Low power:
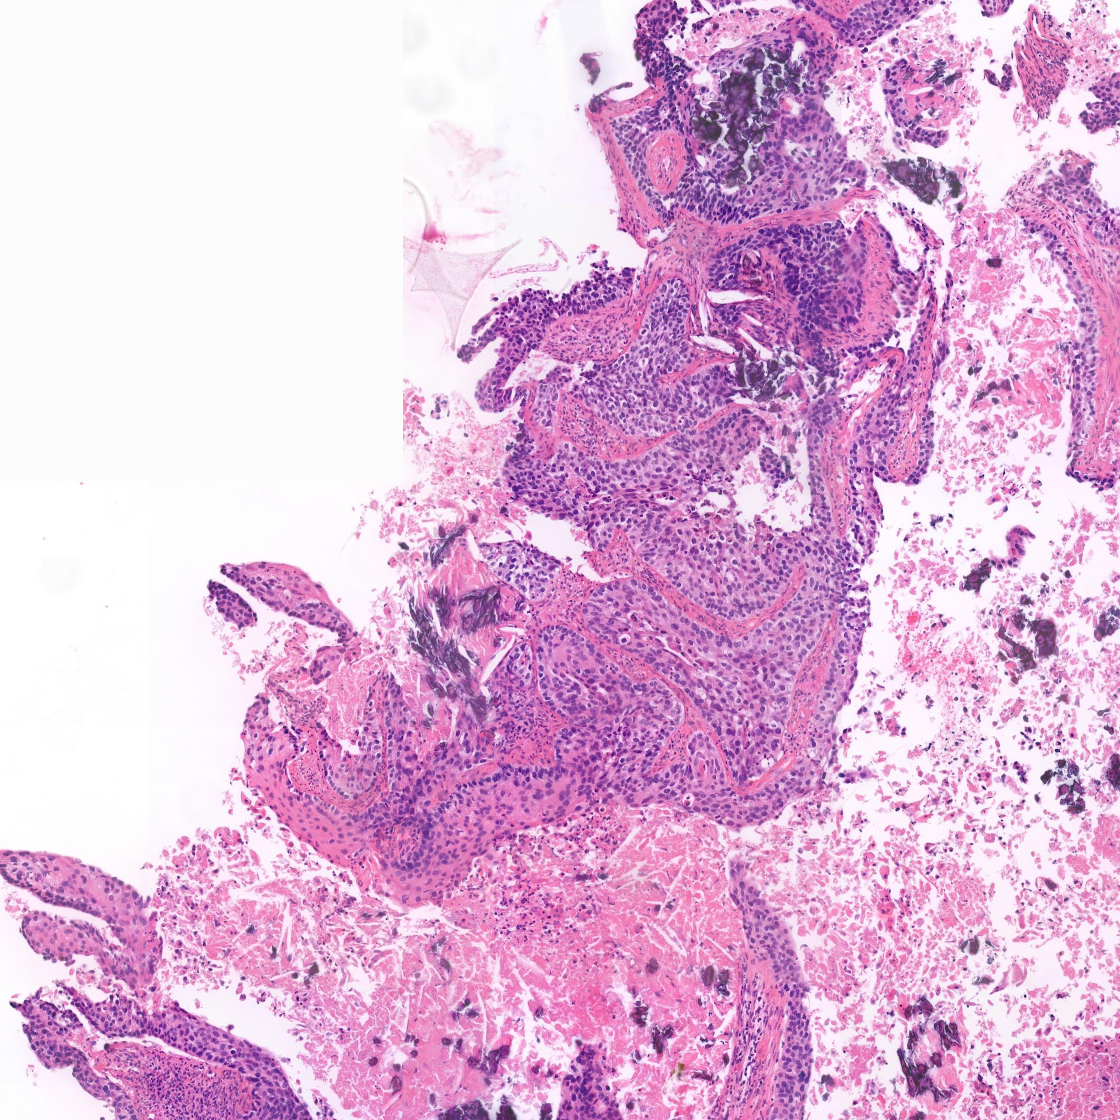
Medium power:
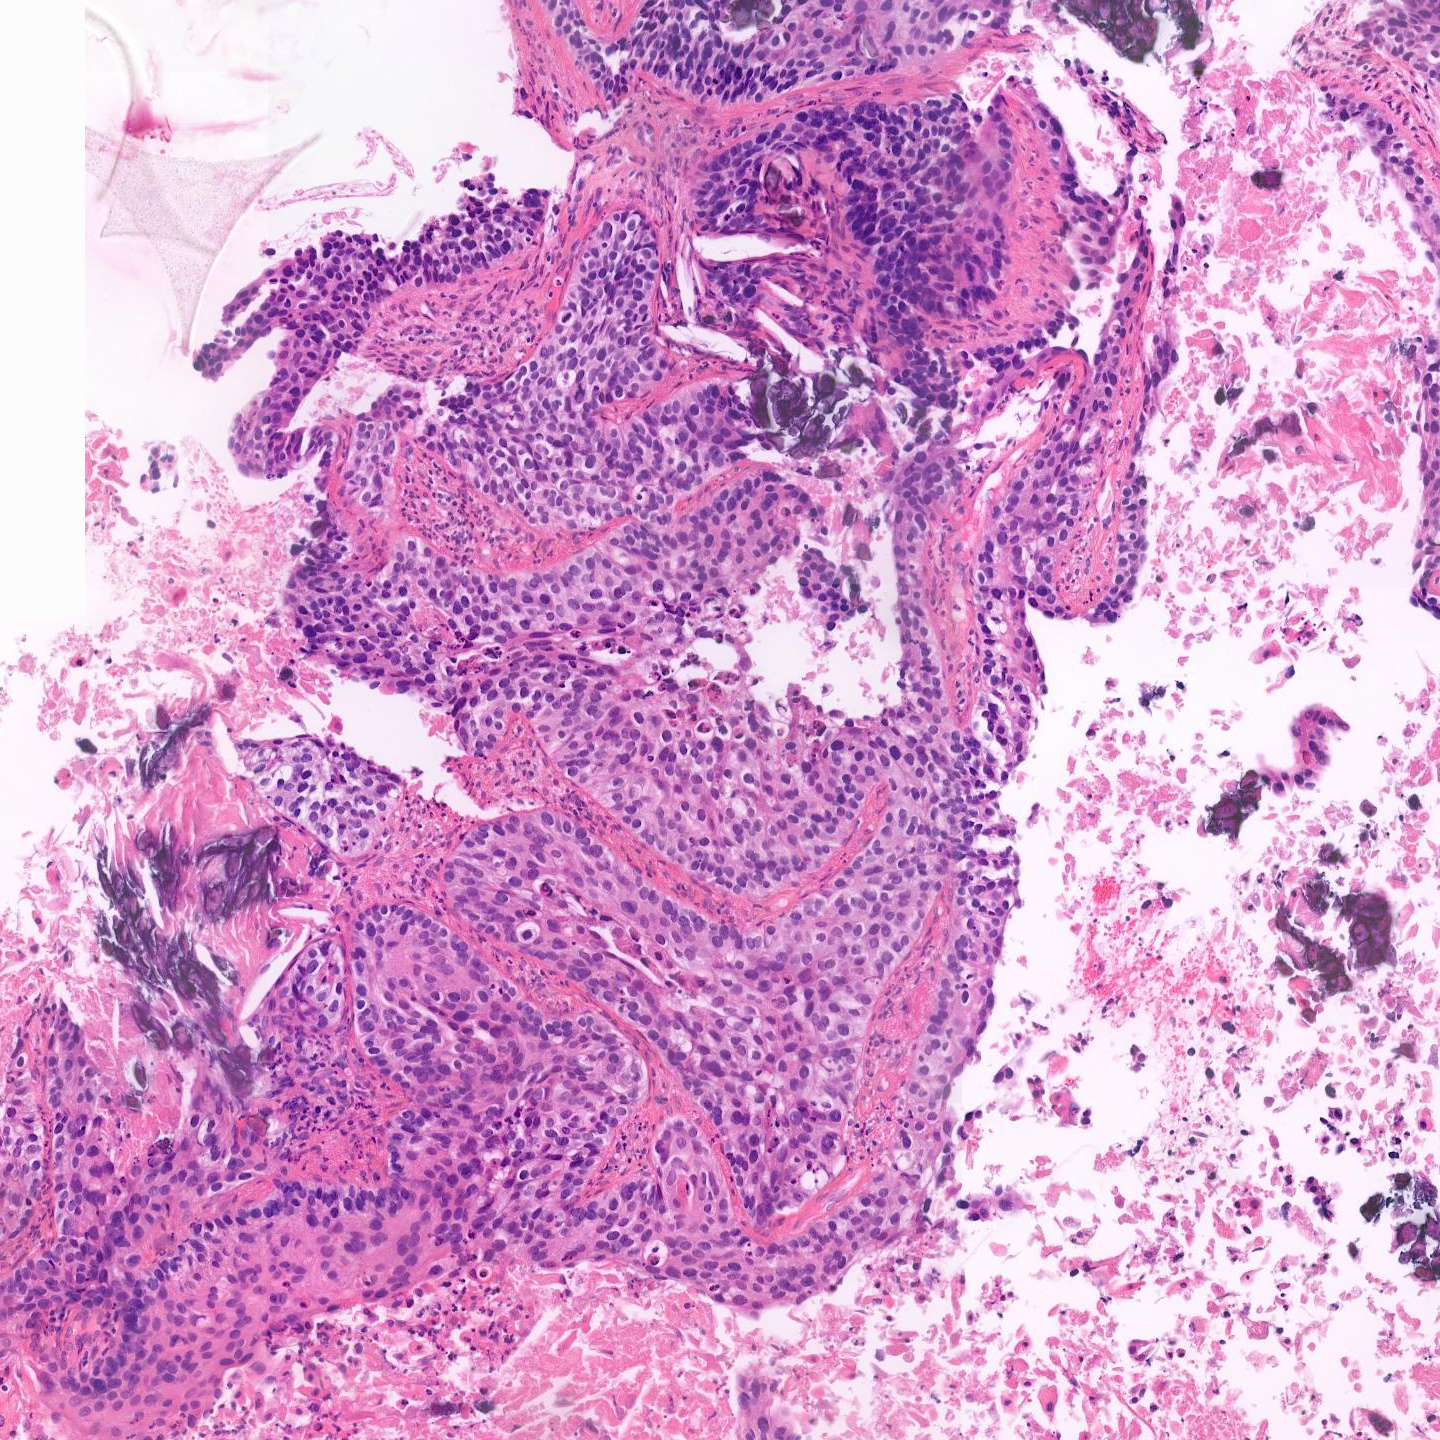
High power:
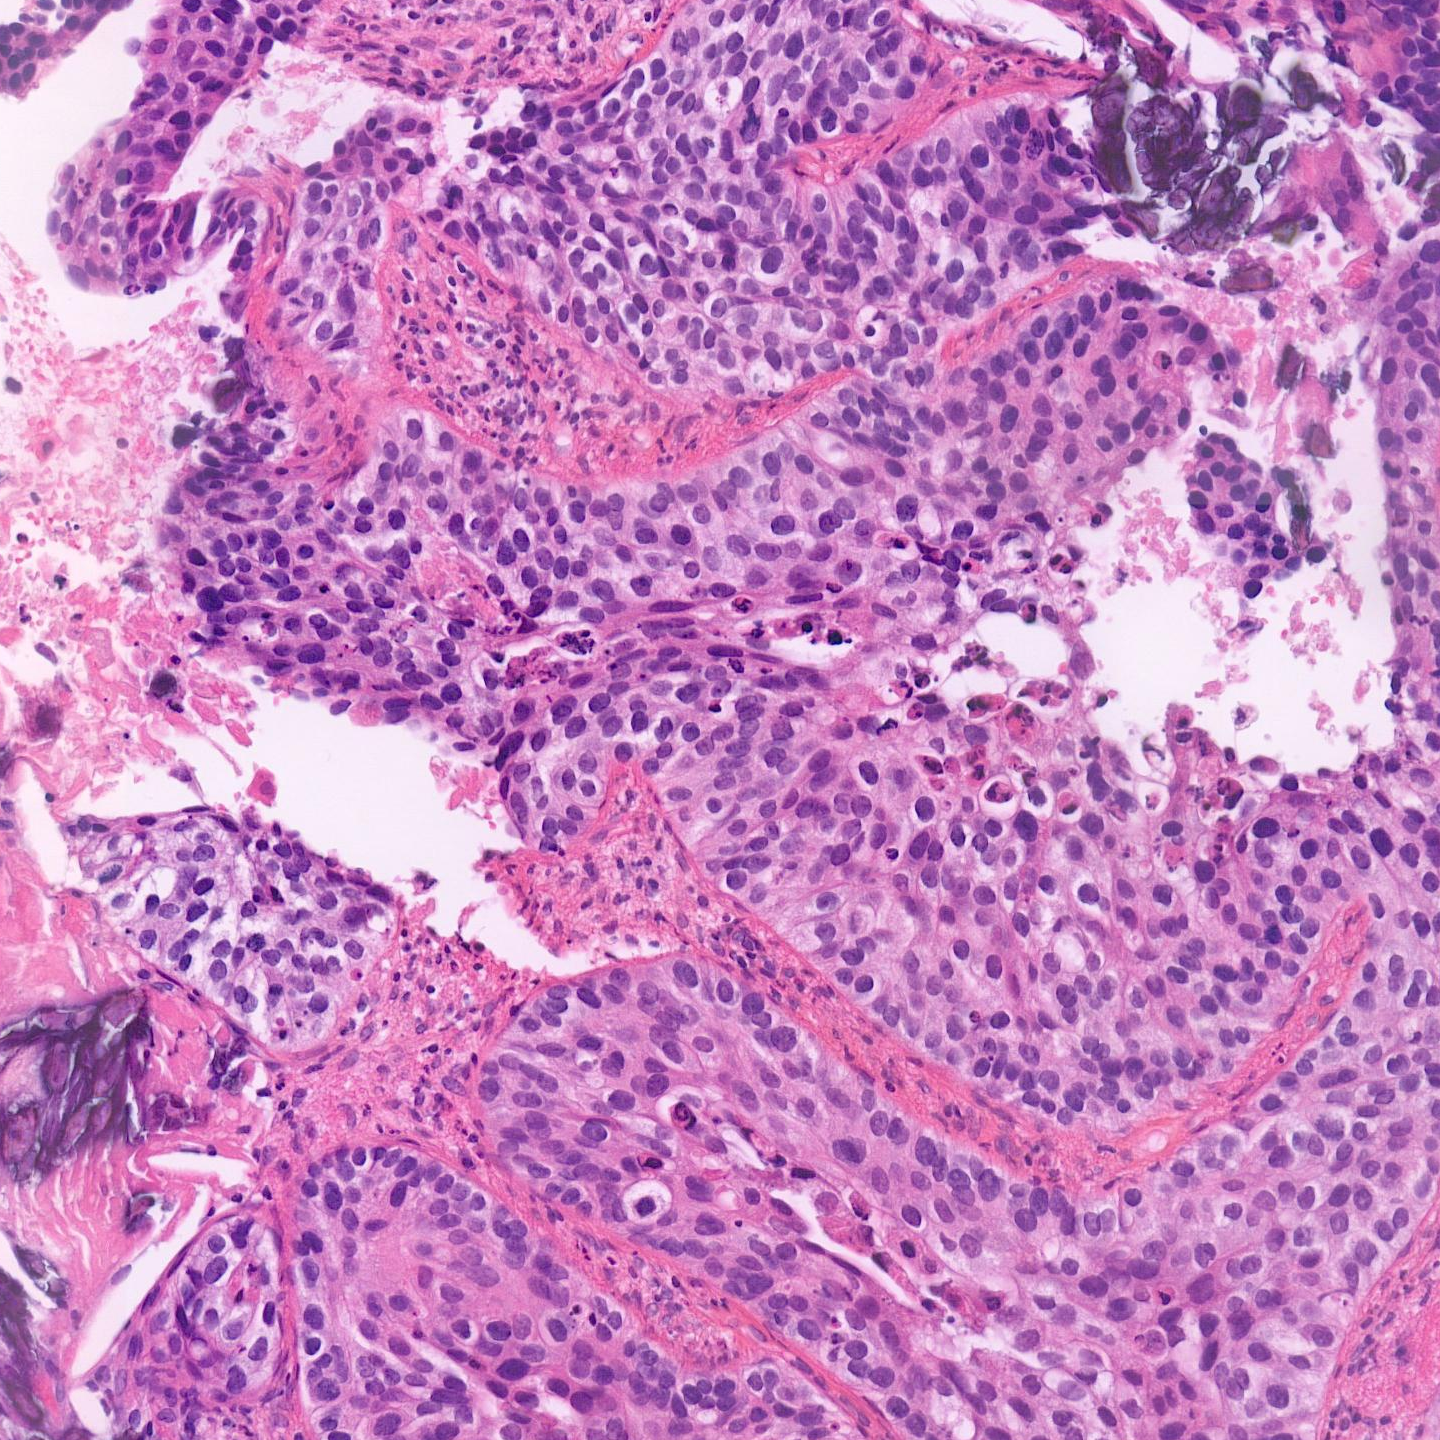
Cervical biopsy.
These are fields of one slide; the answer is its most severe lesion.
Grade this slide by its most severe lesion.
Invasive cancer (squamous carcinoma).